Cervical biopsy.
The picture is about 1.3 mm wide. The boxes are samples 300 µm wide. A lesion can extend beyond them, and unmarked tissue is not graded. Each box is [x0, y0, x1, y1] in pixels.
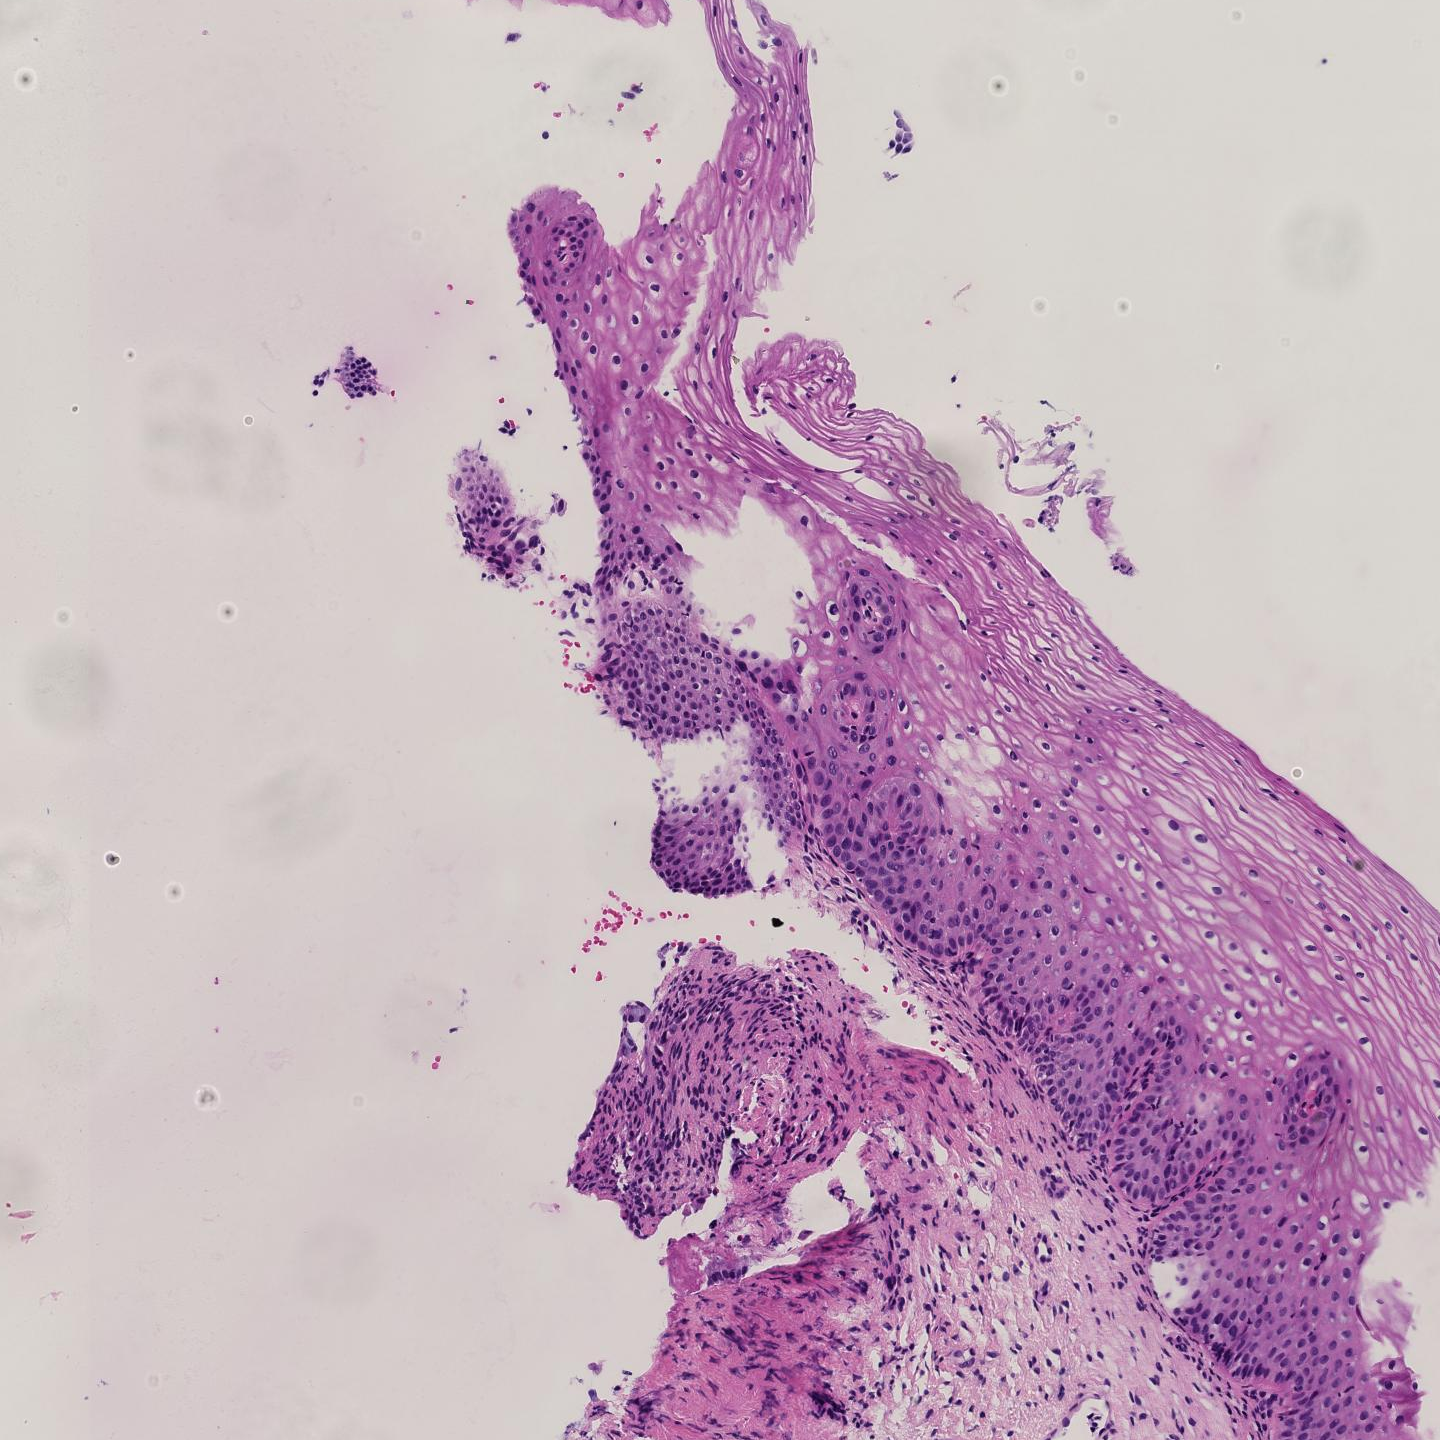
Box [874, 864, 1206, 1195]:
Benign (normal or subnormal).